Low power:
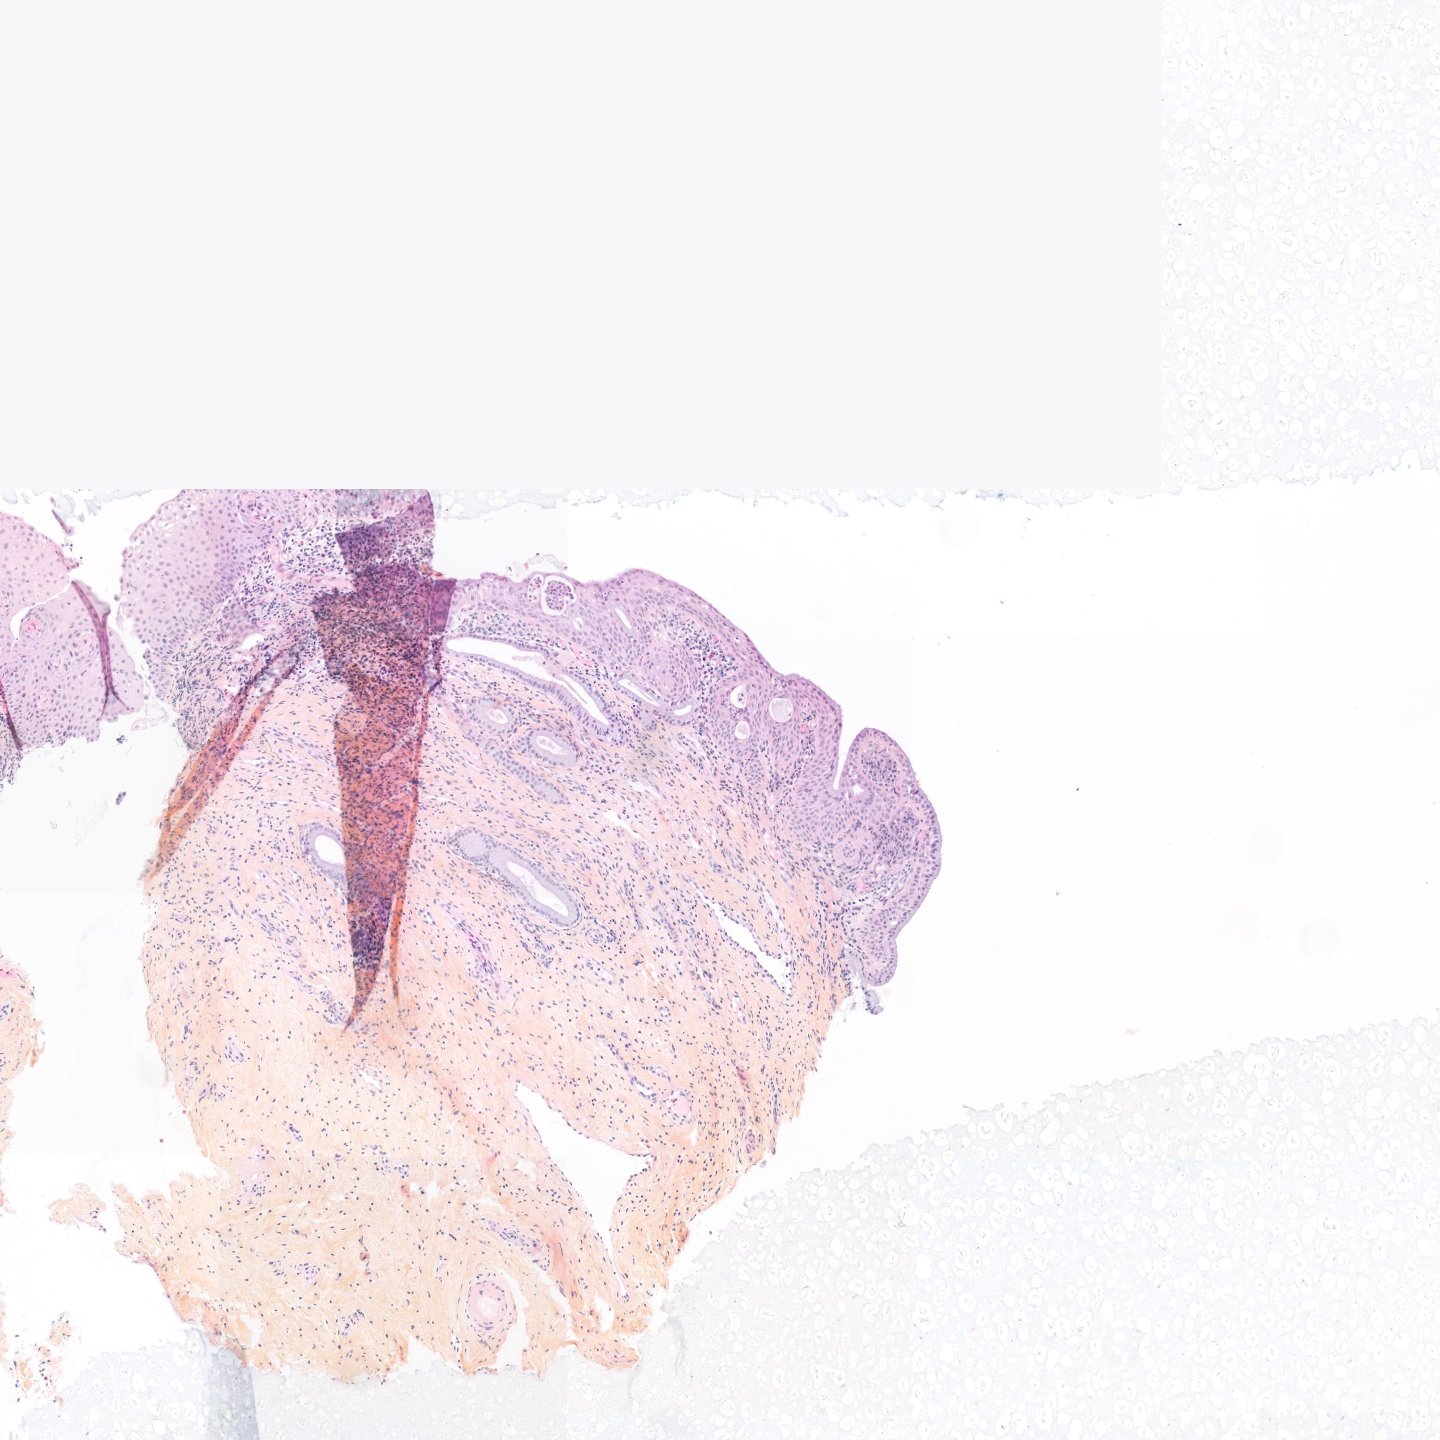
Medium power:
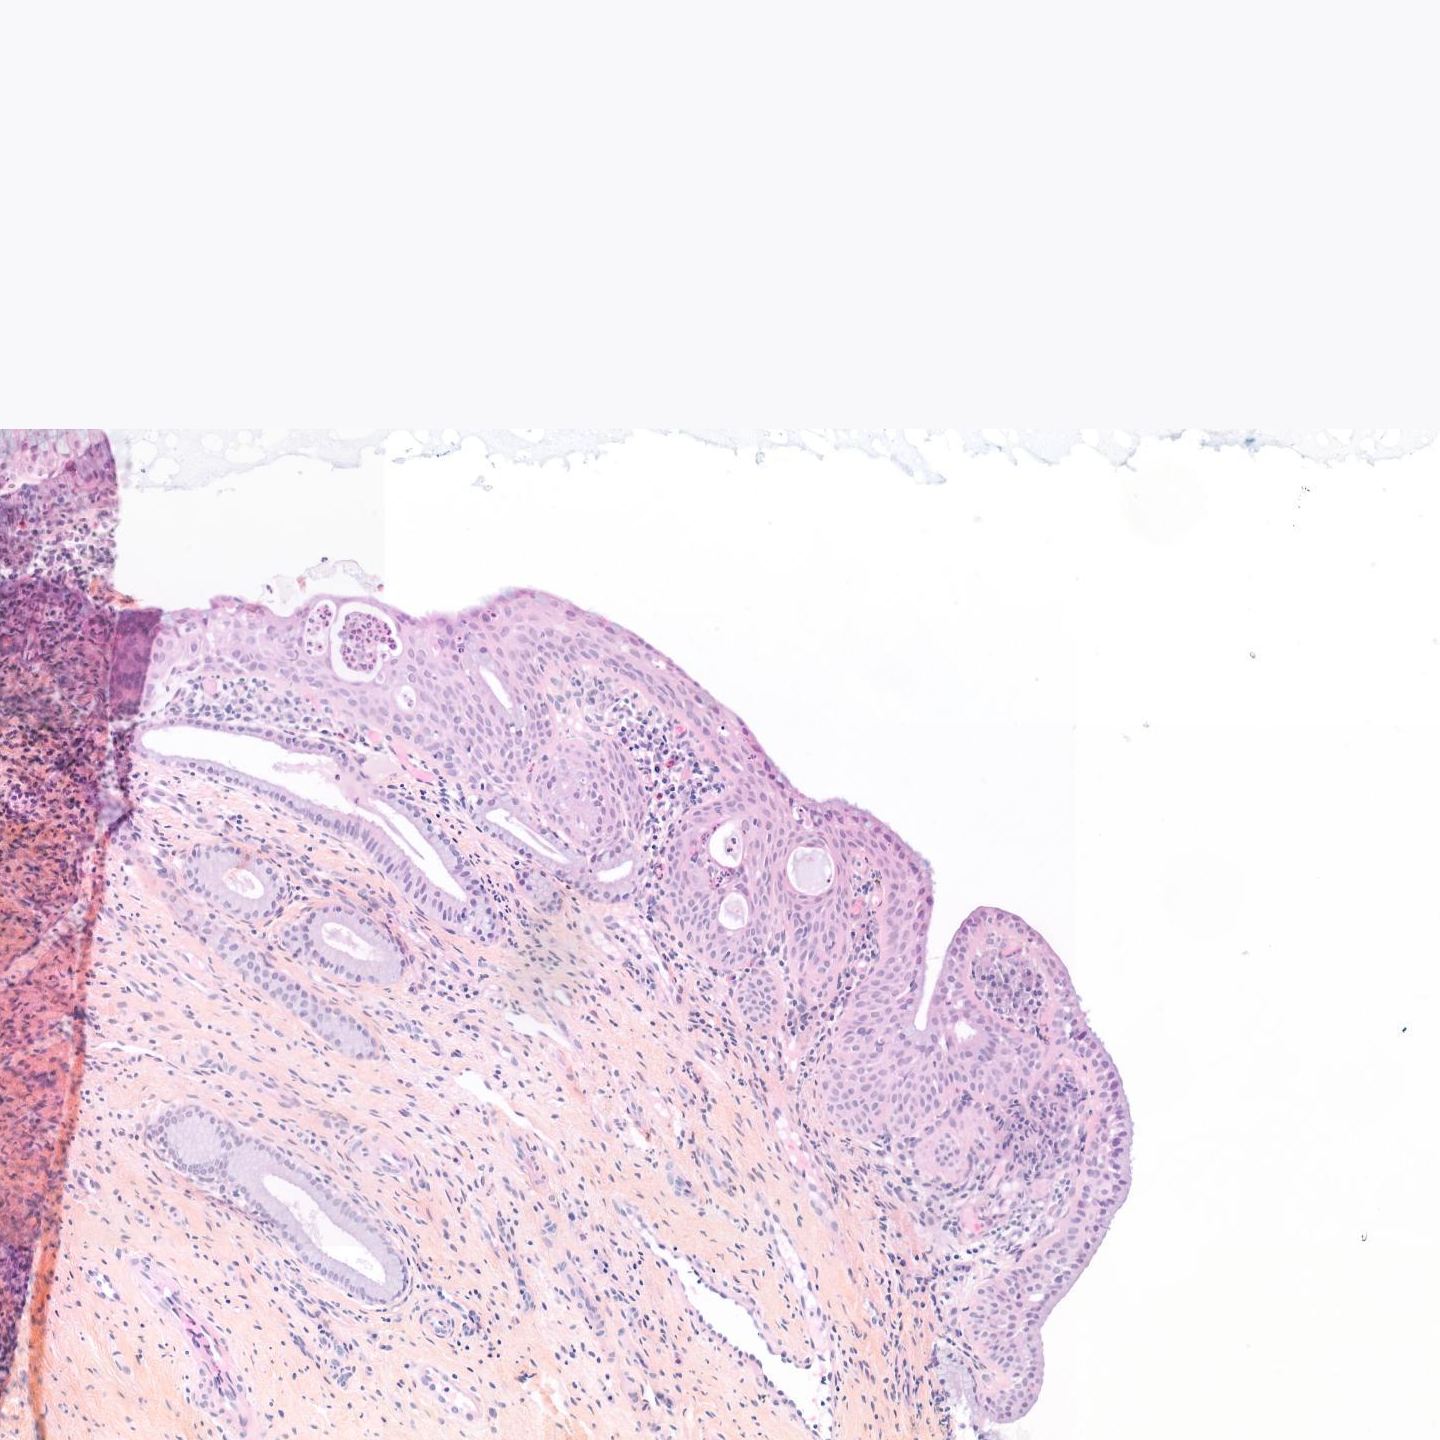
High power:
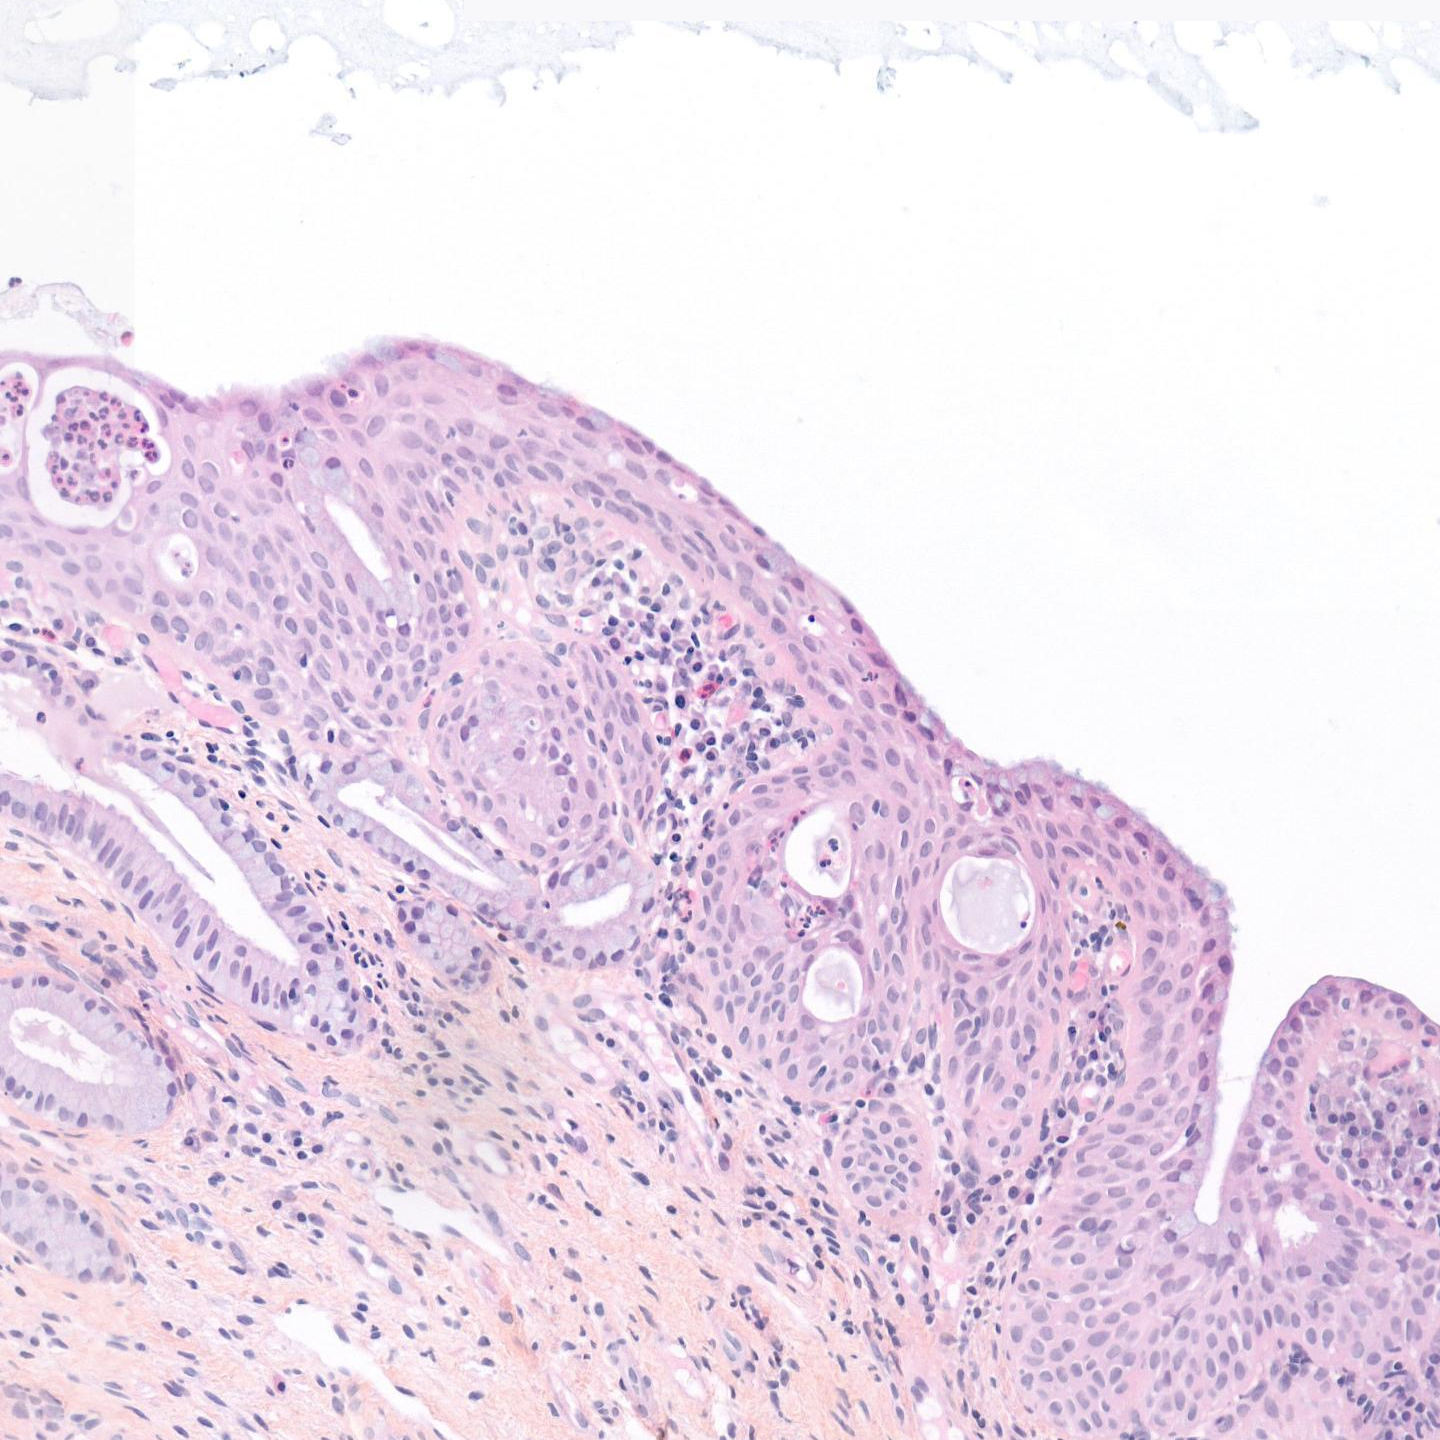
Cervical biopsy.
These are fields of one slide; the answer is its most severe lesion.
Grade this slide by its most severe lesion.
Benign (normal or subnormal).